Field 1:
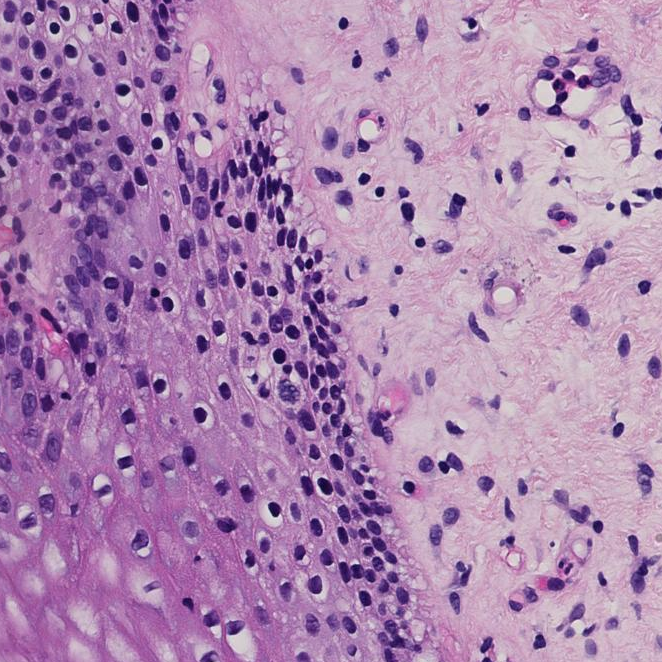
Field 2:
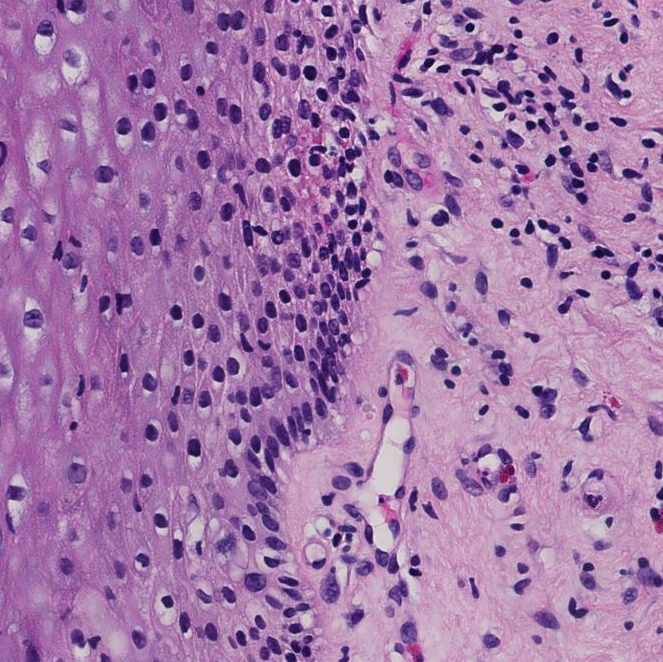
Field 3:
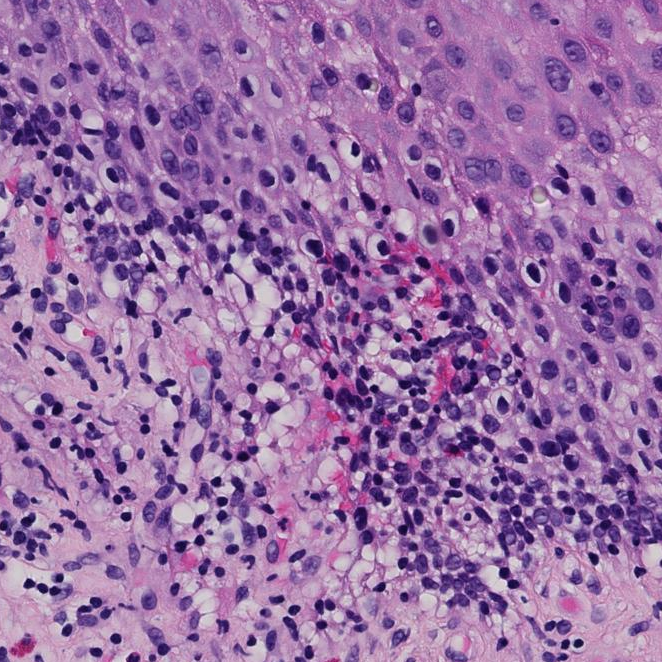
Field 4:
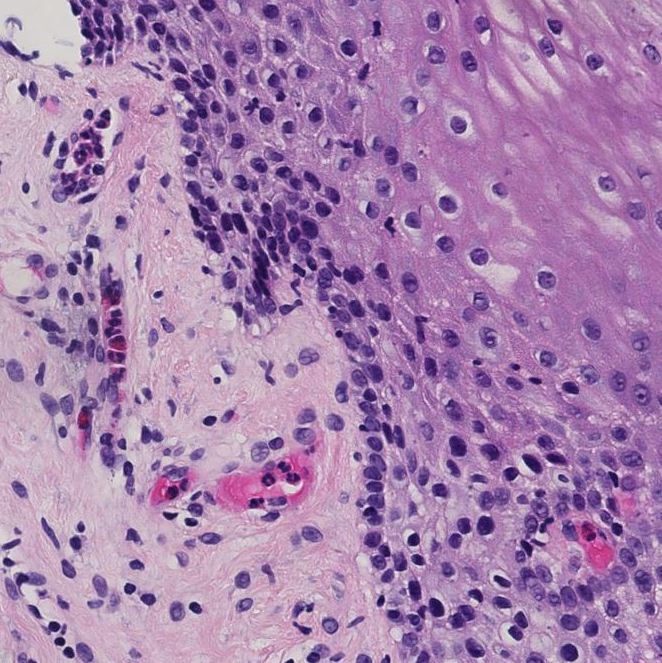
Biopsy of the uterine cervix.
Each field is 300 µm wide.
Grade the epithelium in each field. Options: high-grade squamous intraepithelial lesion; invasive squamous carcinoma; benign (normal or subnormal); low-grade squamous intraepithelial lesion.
Field 1: benign (normal or subnormal).
Field 2: benign (normal or subnormal).
Field 3: benign (normal or subnormal).
Field 4: benign (normal or subnormal).